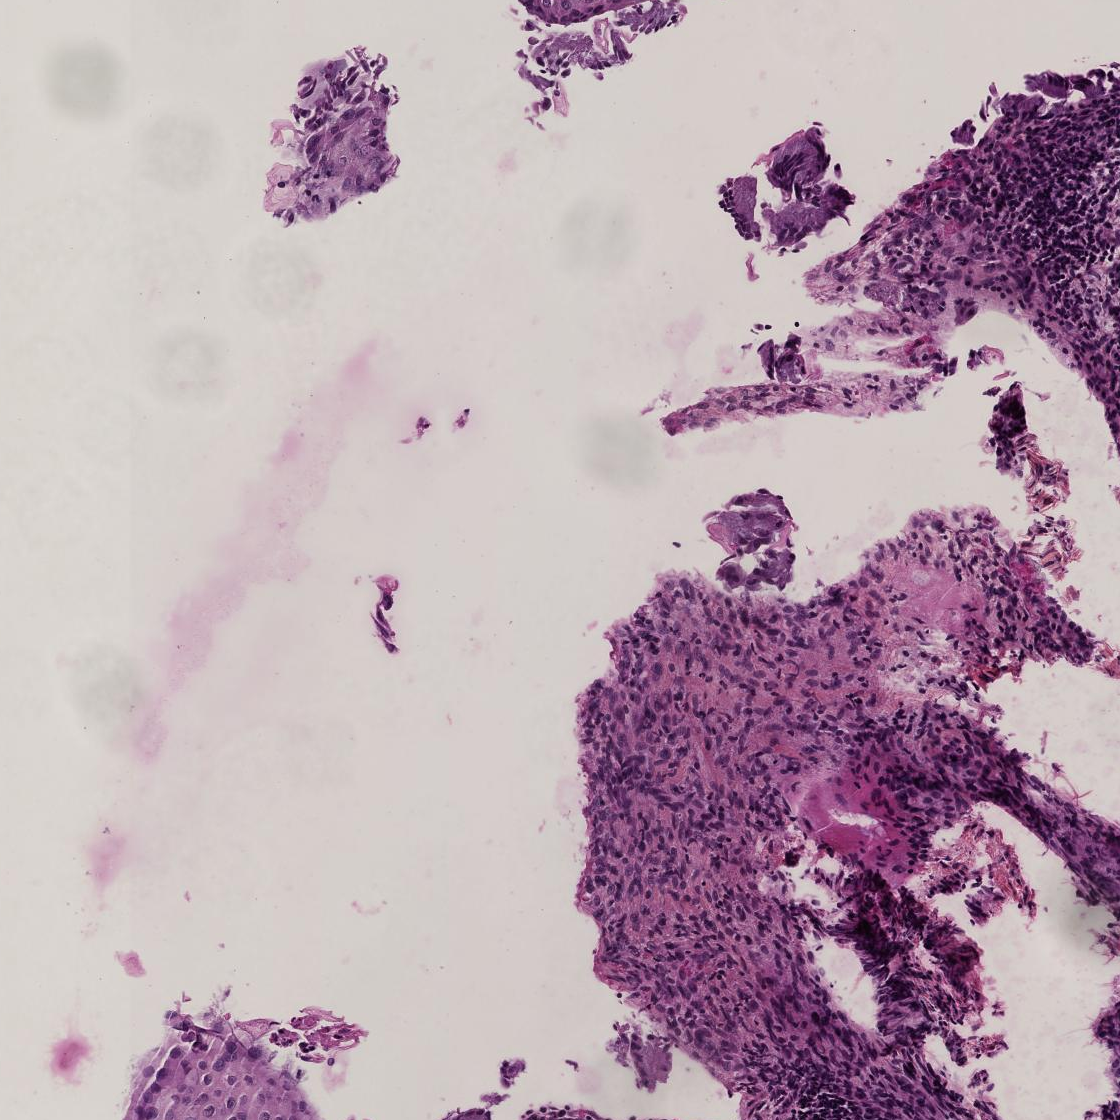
Biopsy of the uterine cervix.
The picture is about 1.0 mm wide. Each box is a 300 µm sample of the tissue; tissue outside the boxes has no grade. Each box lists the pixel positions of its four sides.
High-grade squamous intraepithelial lesion: left=535, top=592, right=867, bottom=924